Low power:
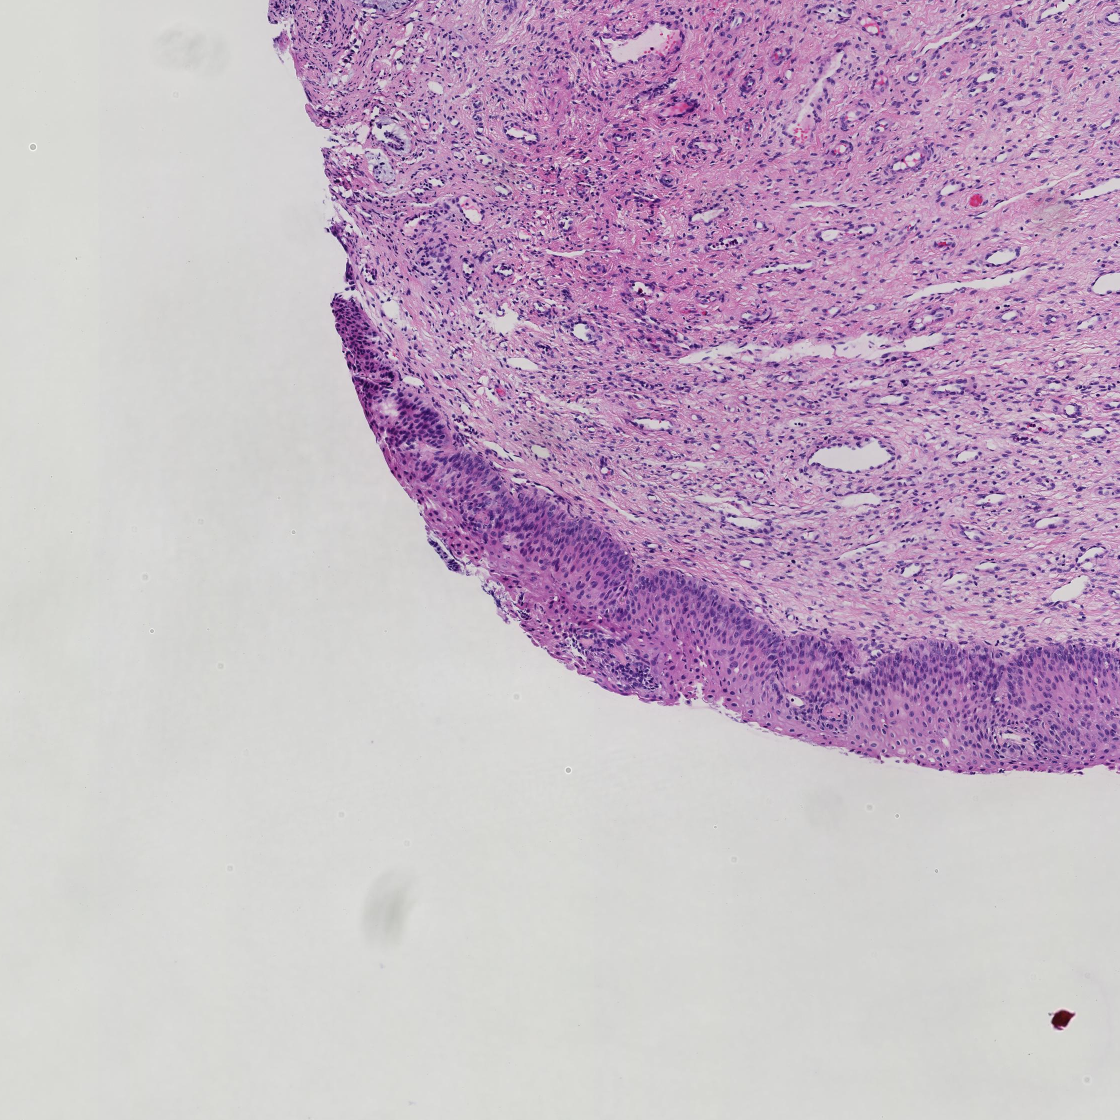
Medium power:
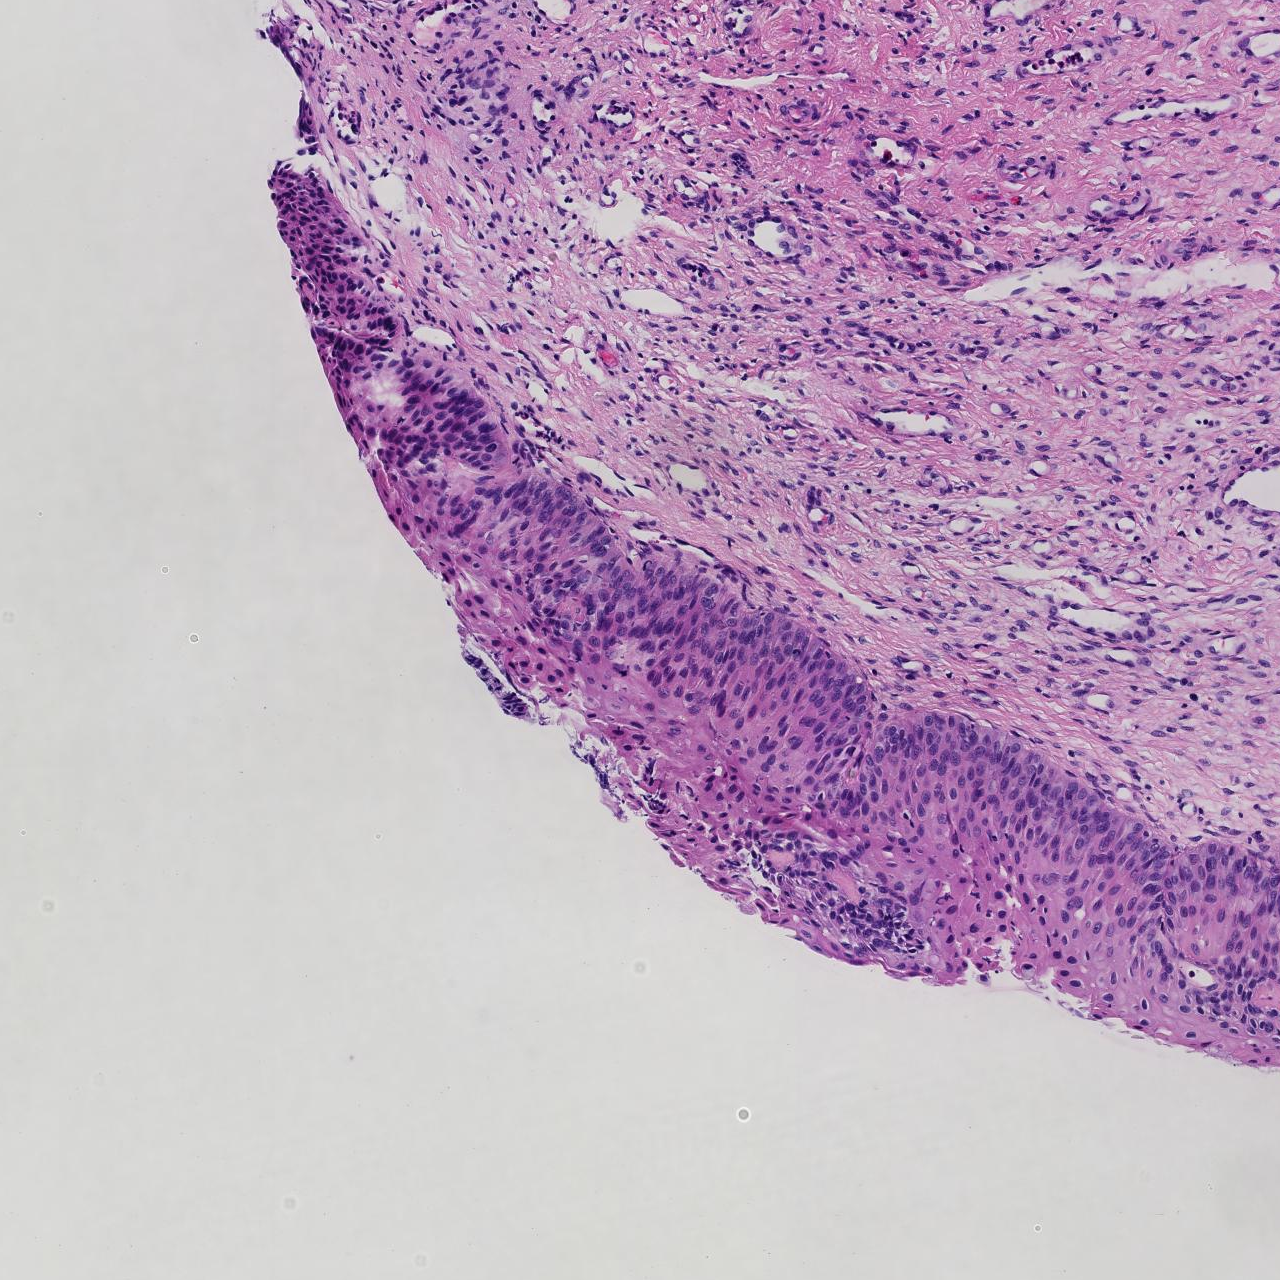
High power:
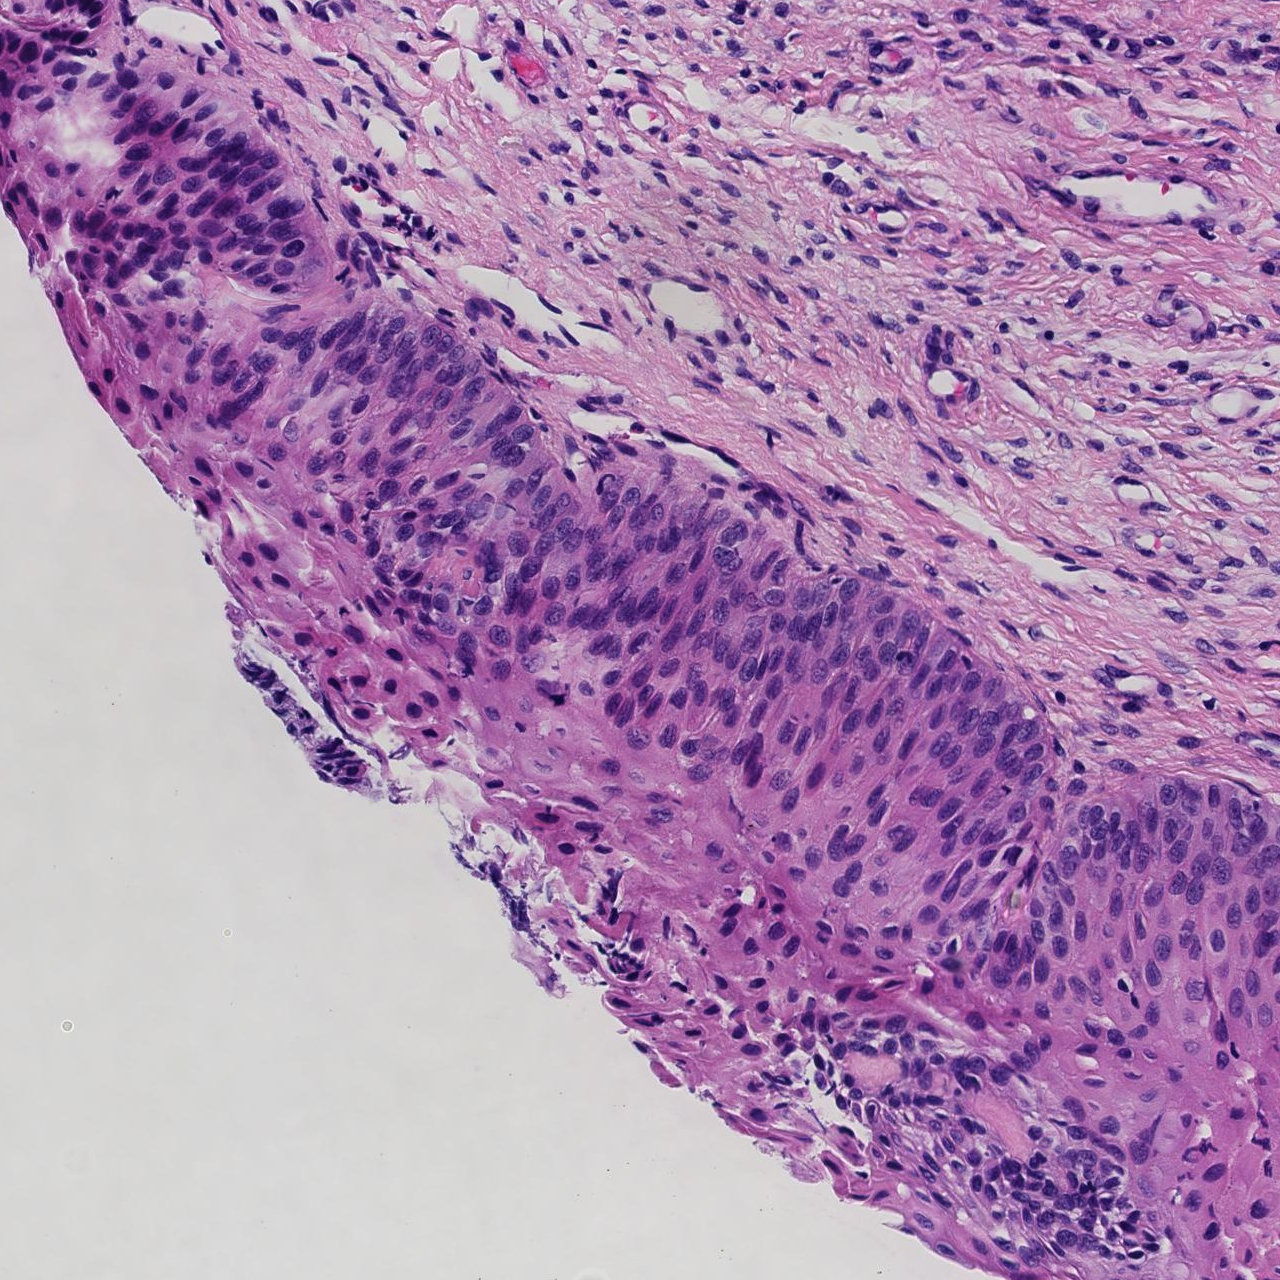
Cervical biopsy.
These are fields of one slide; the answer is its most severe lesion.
Slide grade: low-grade squamous intraepithelial lesion.